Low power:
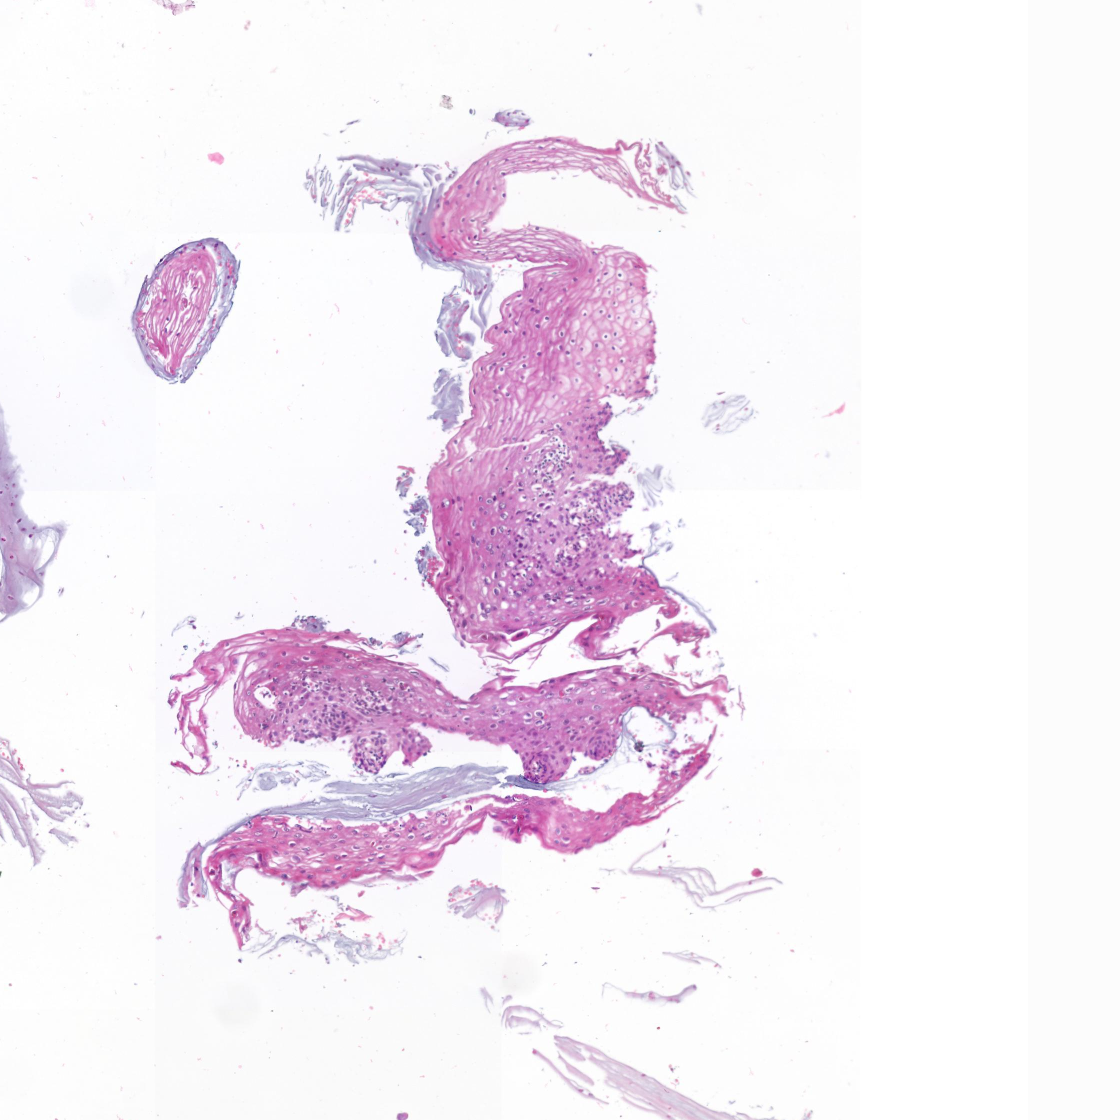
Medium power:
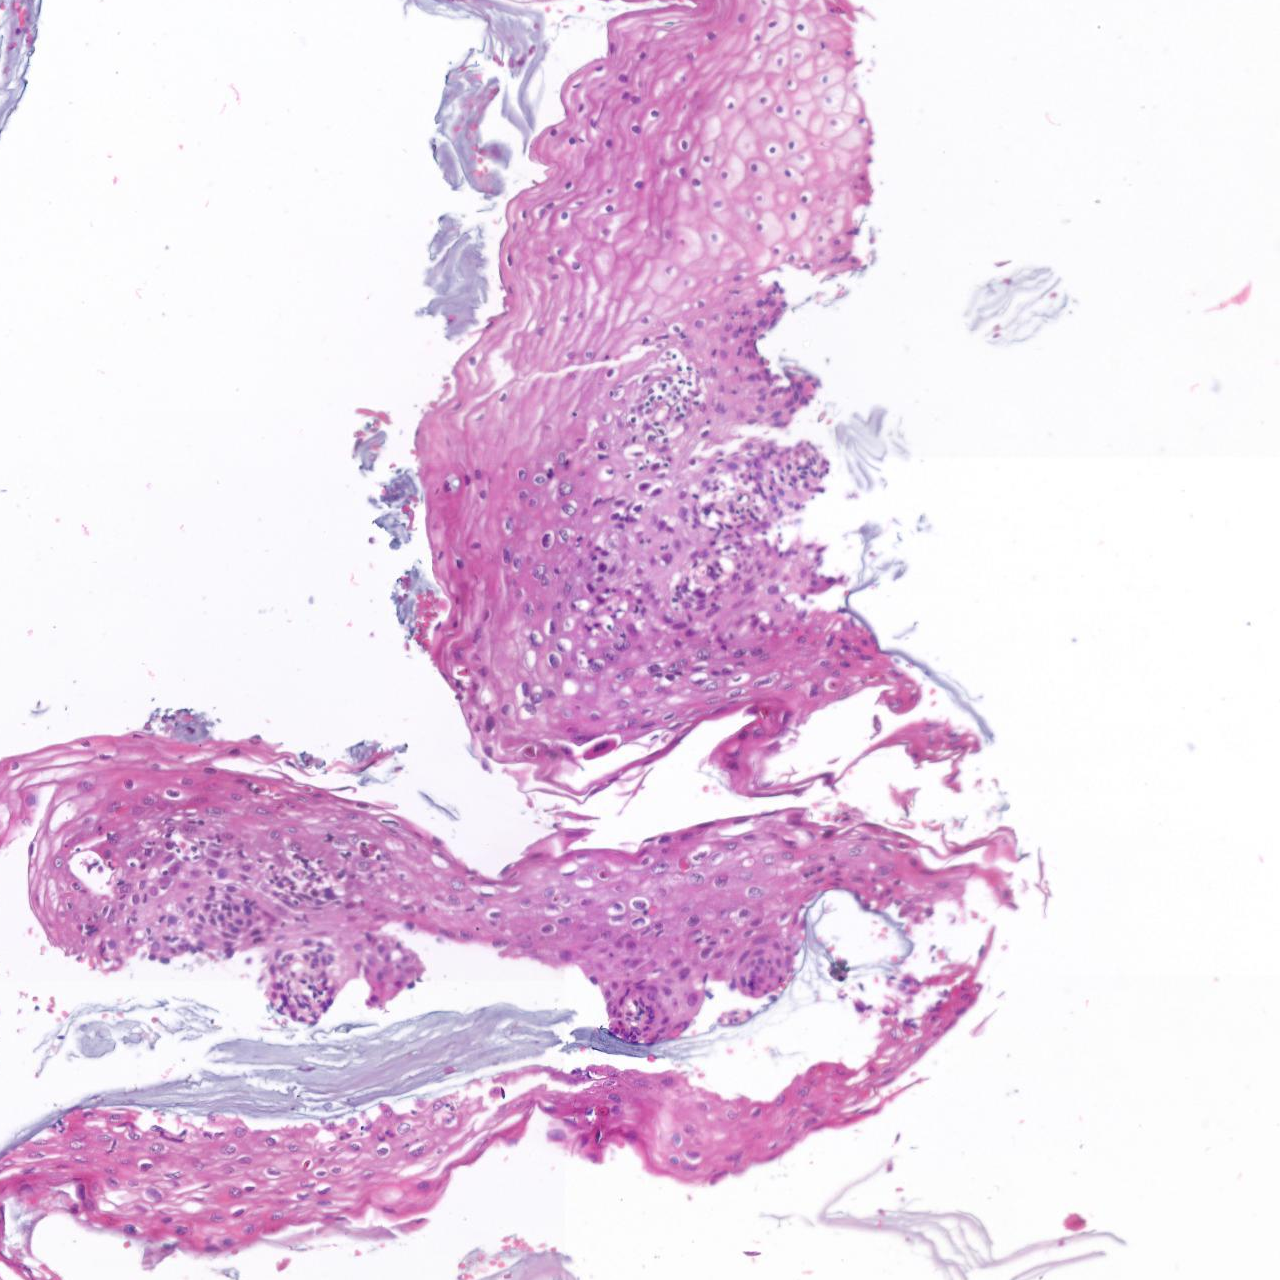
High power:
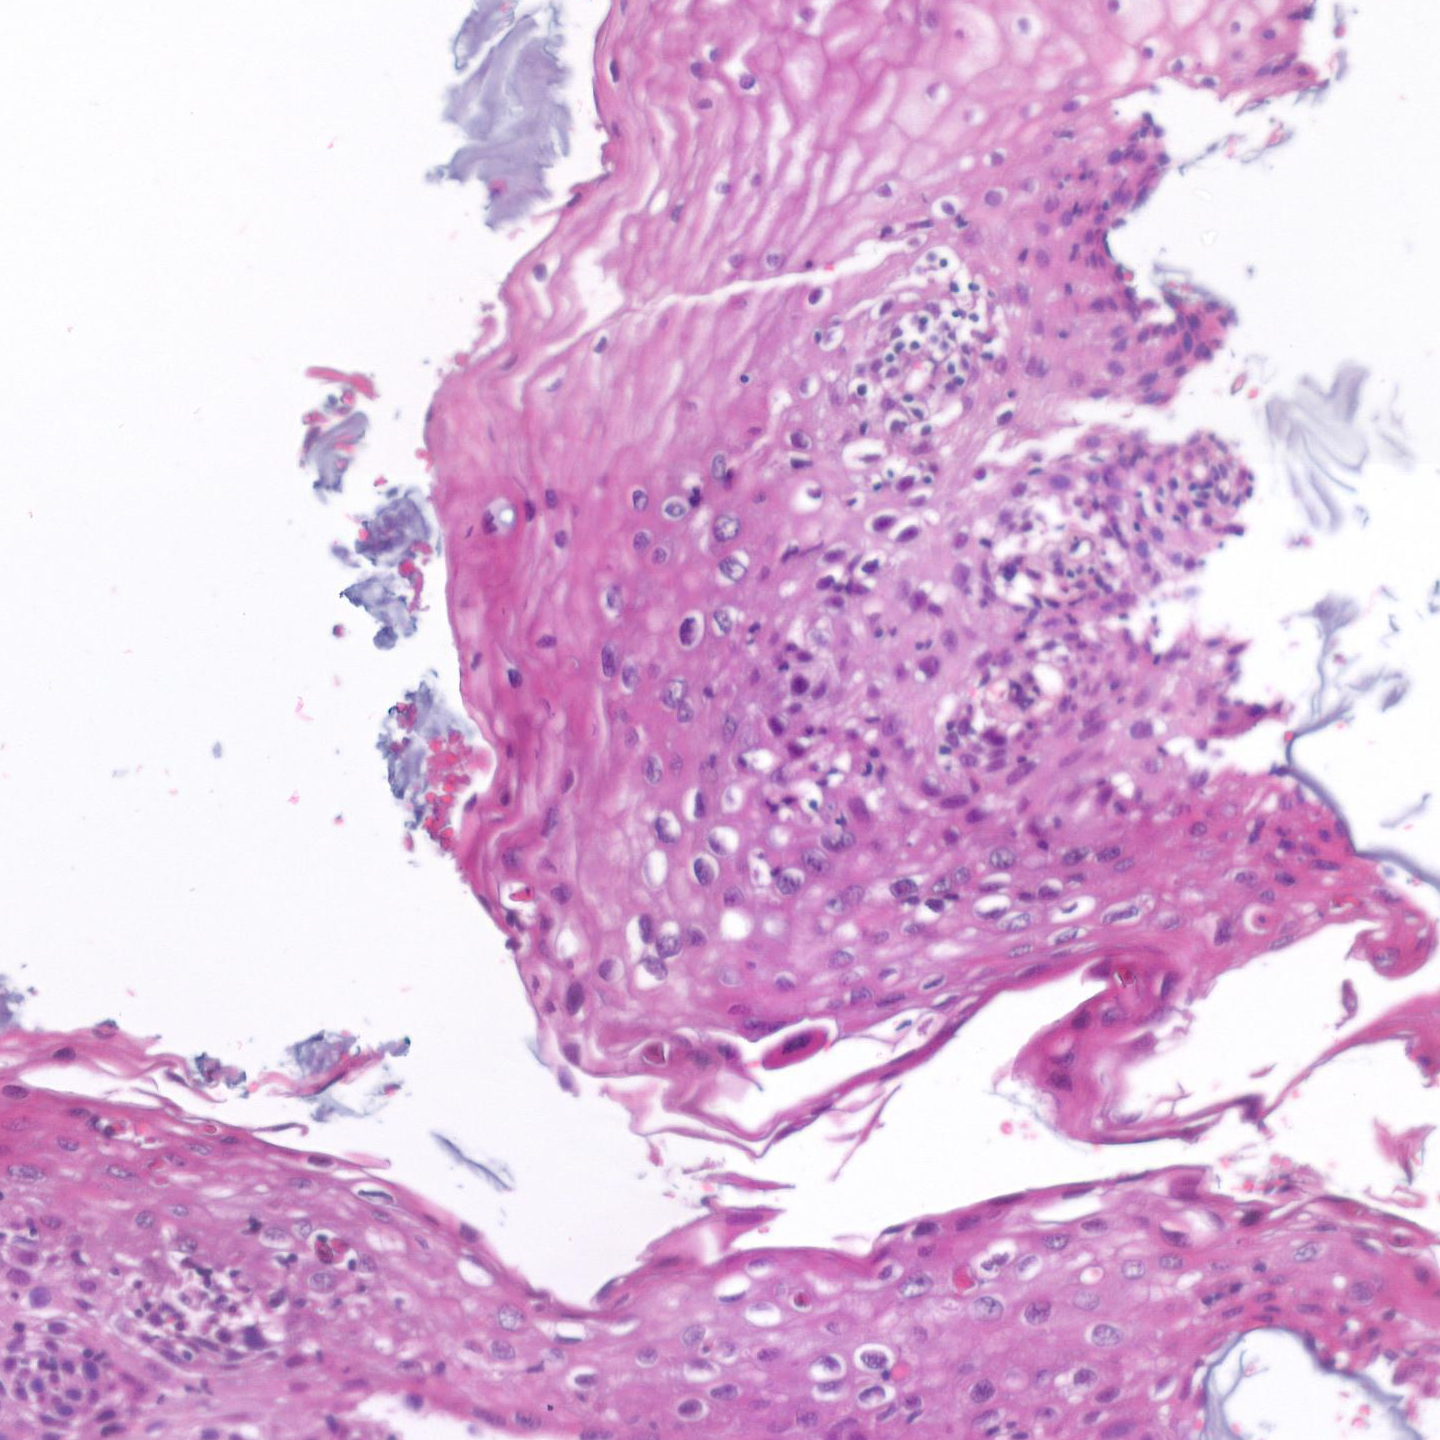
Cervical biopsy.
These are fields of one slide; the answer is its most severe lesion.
Most severe finding on the slide: low-grade squamous intraepithelial lesion.